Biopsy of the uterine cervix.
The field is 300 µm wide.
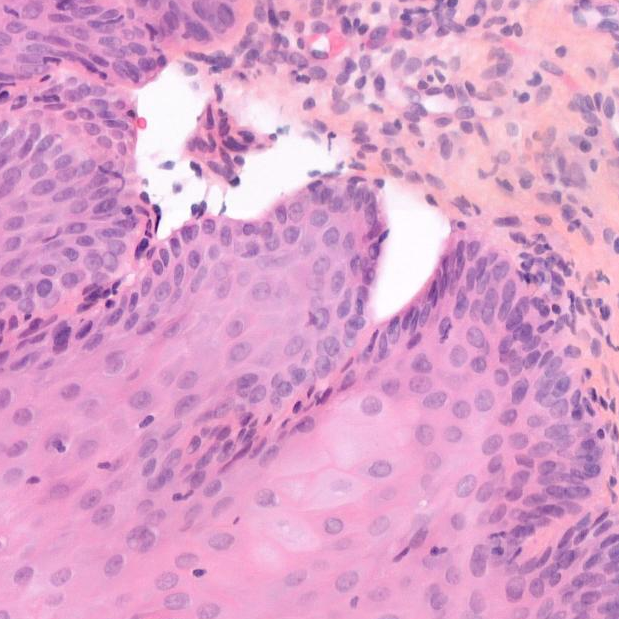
Benign (normal or subnormal).